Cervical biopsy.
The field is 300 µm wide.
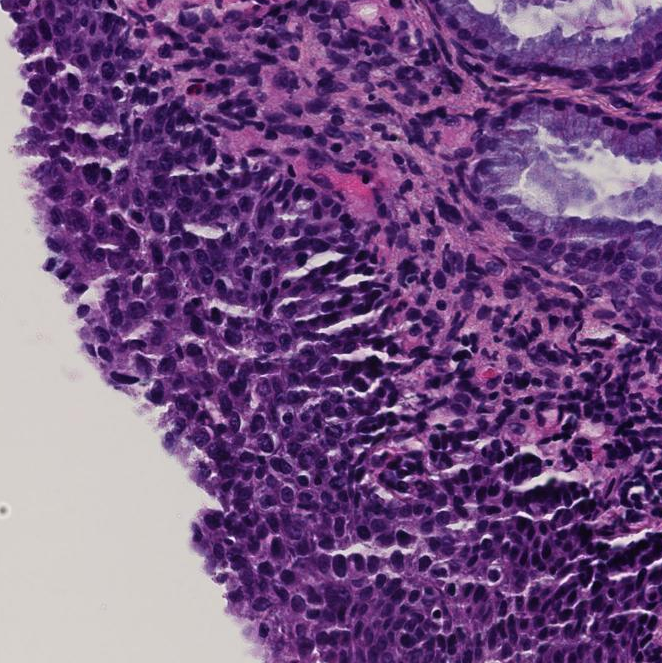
High-grade squamous intraepithelial lesion.